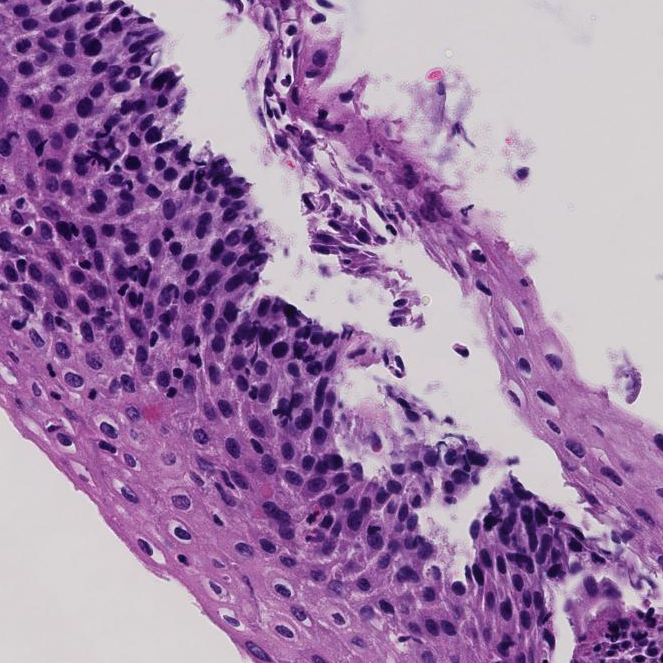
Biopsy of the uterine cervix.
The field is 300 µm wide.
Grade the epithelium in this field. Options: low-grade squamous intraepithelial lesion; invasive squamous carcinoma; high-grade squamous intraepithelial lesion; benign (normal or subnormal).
Benign (normal or subnormal).